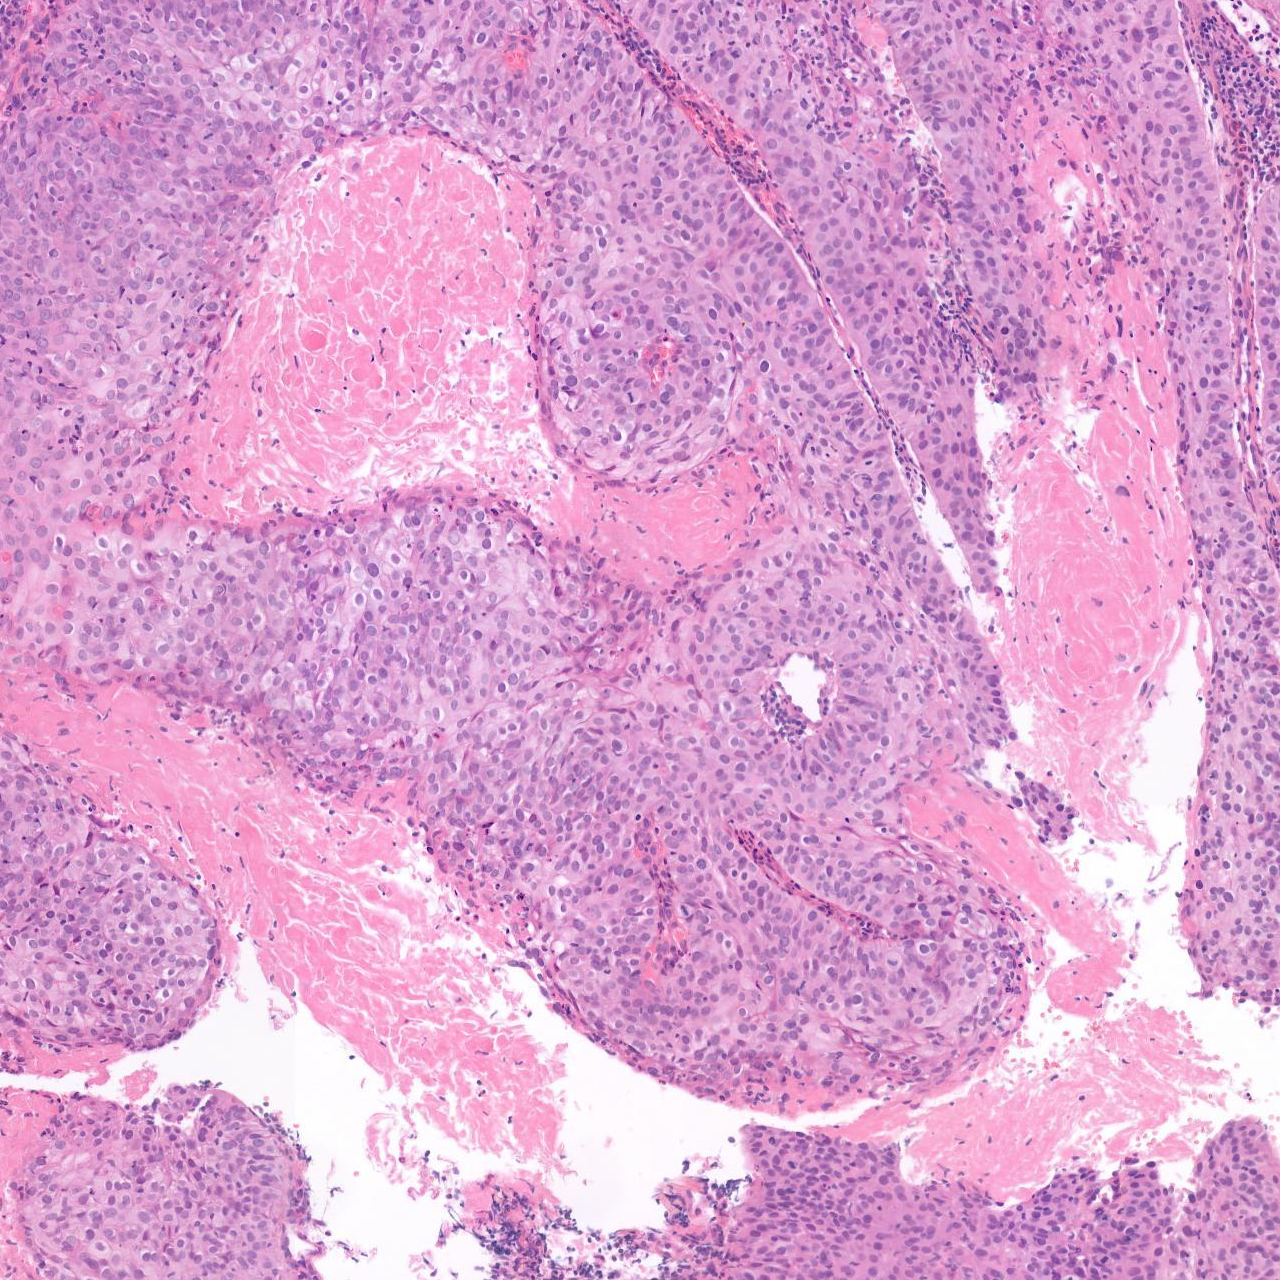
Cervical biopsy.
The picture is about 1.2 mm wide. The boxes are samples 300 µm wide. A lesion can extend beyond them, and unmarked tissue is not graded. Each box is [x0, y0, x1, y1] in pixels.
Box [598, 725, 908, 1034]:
Invasive cancer (squamous carcinoma).